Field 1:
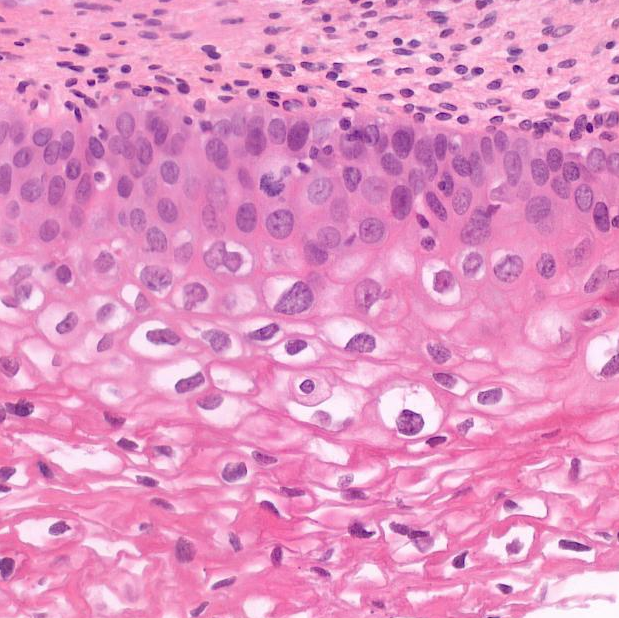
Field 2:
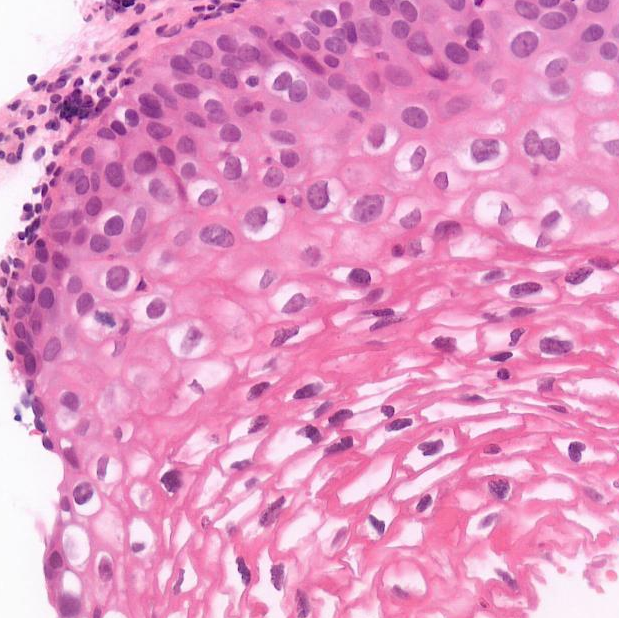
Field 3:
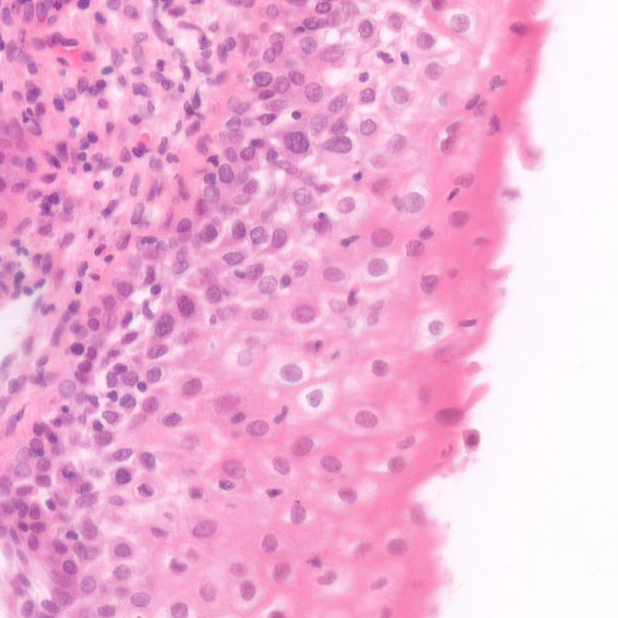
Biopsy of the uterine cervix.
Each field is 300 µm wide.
Field 1: low-grade squamous intraepithelial lesion.
Field 2: low-grade squamous intraepithelial lesion.
Field 3: low-grade squamous intraepithelial lesion.